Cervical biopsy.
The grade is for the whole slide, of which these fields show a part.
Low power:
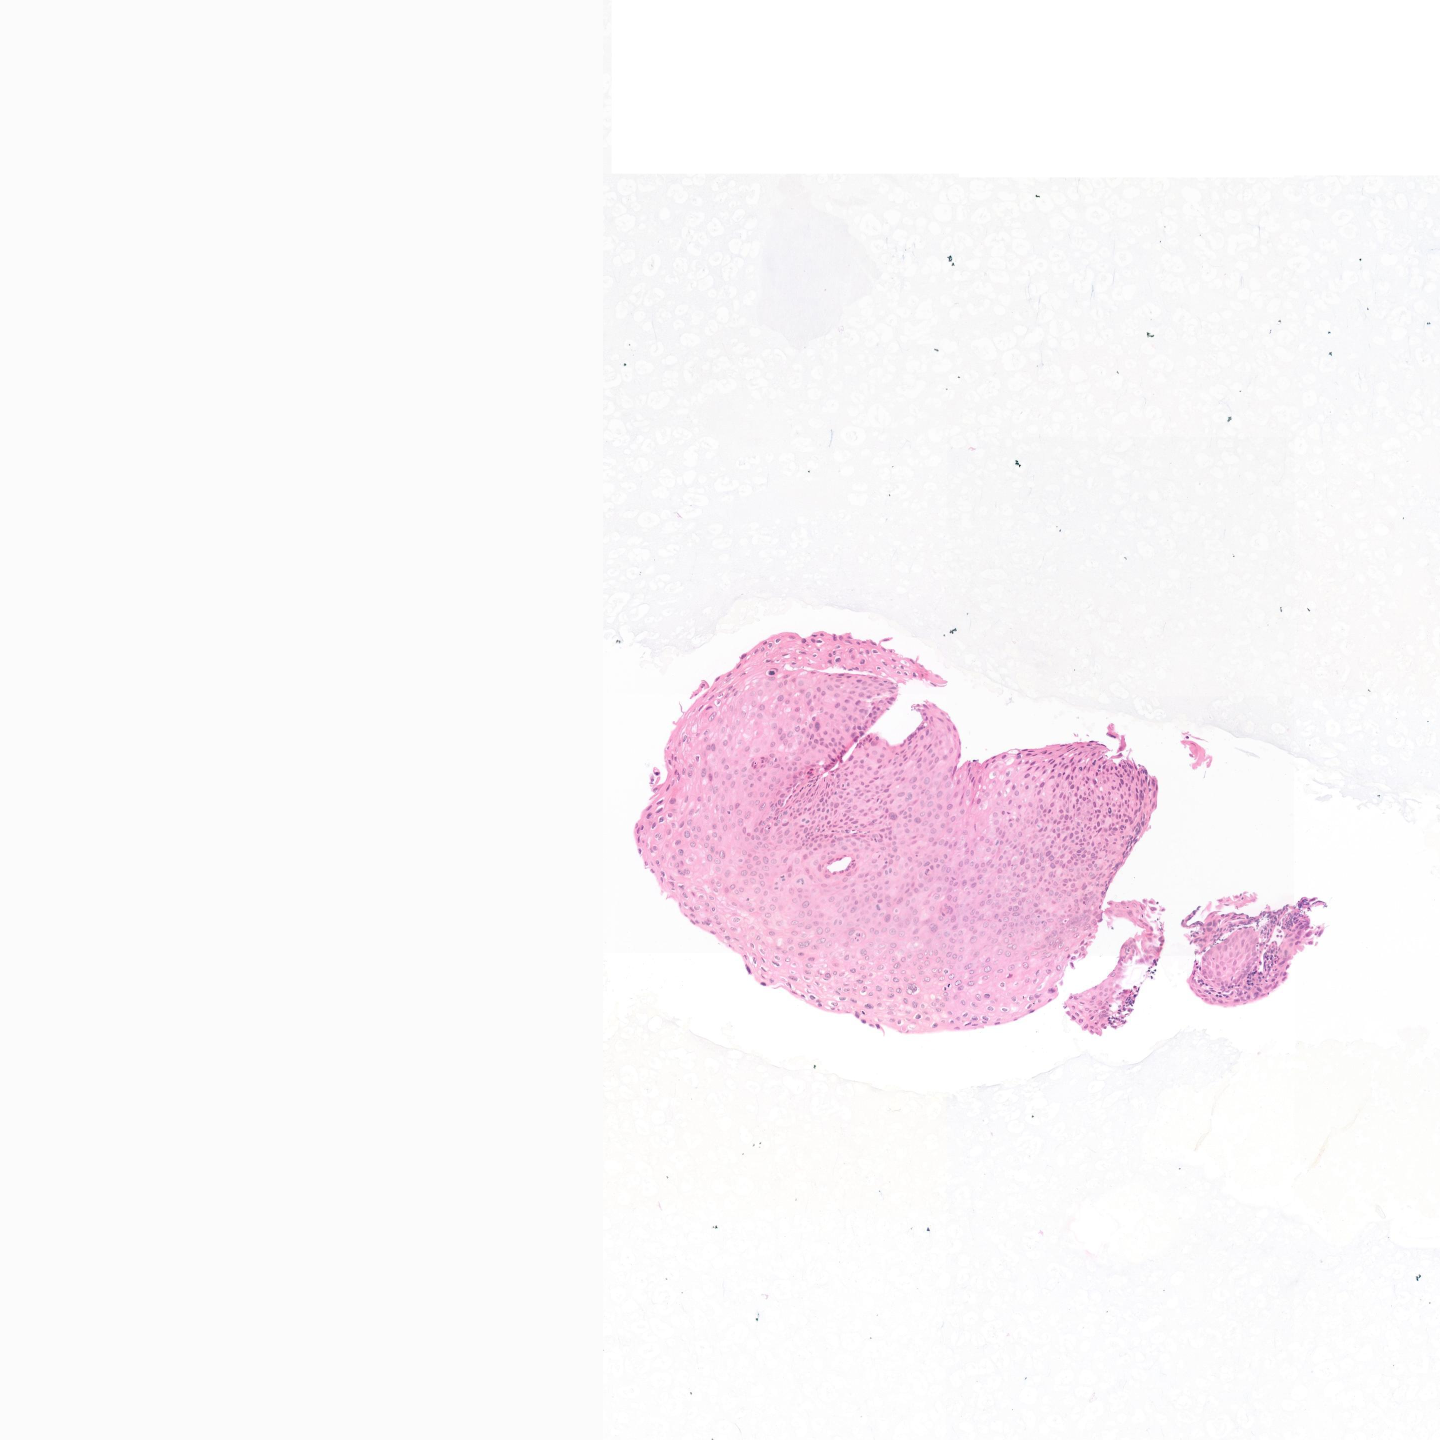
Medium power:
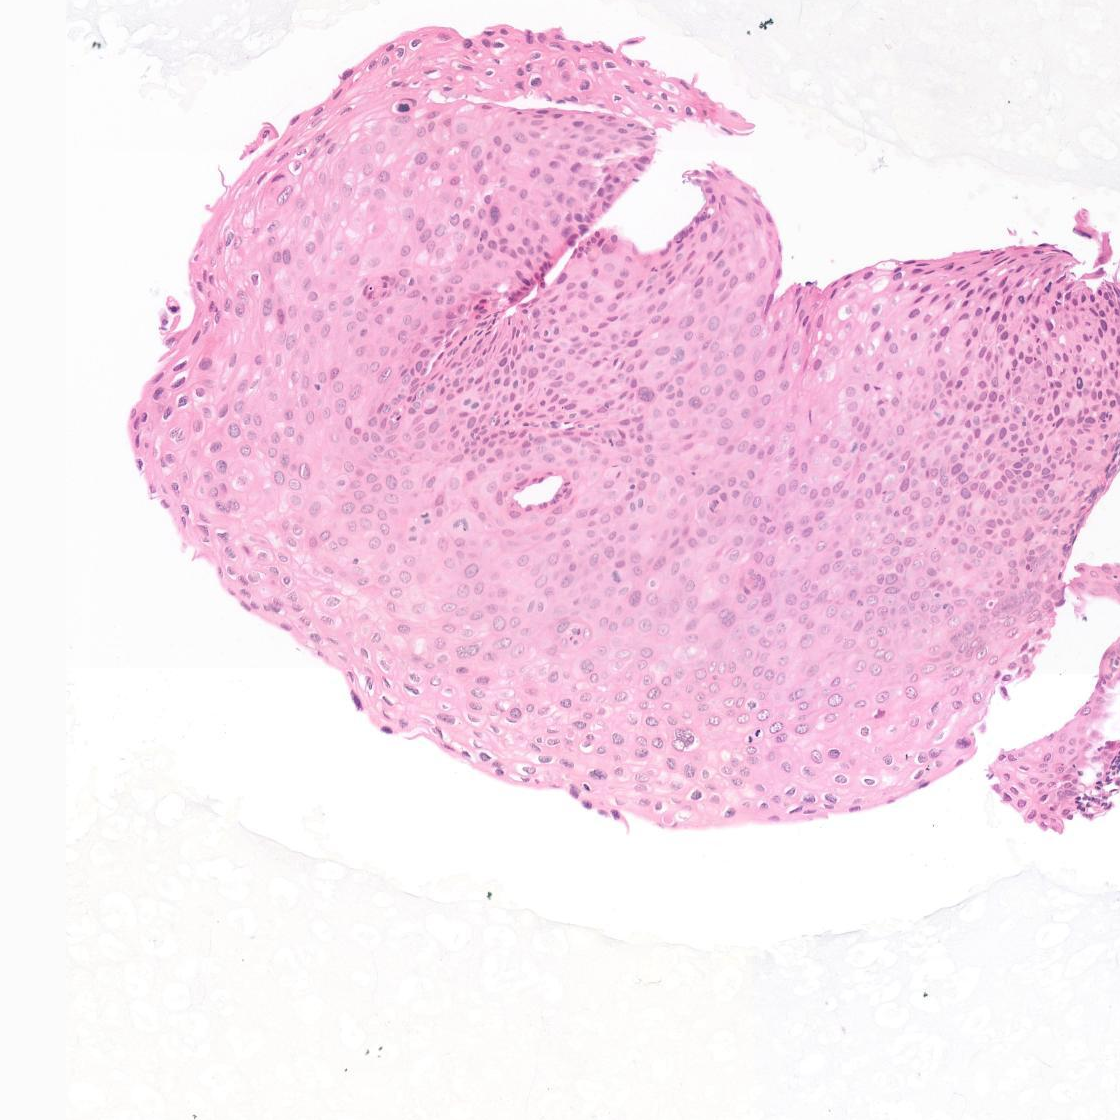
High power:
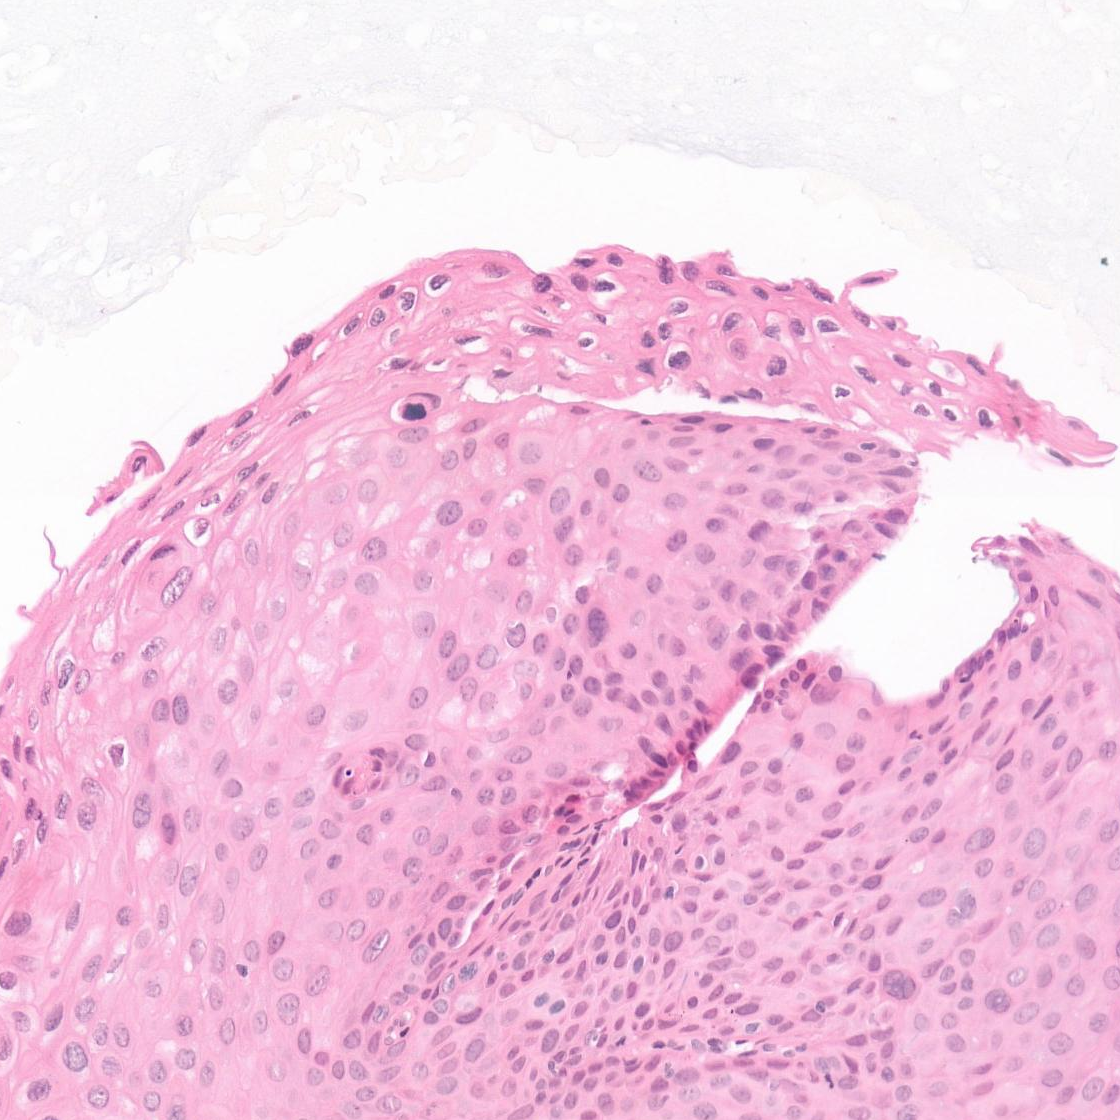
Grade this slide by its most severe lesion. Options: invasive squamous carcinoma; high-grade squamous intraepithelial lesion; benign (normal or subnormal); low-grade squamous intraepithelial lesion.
High-grade squamous intraepithelial lesion.